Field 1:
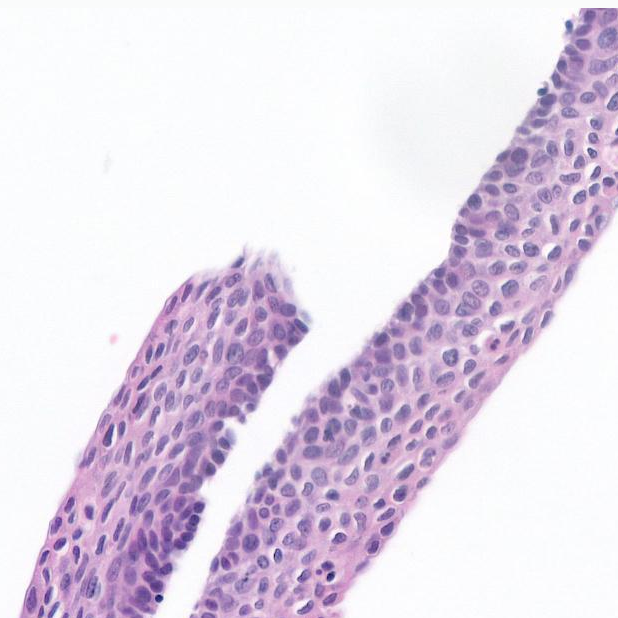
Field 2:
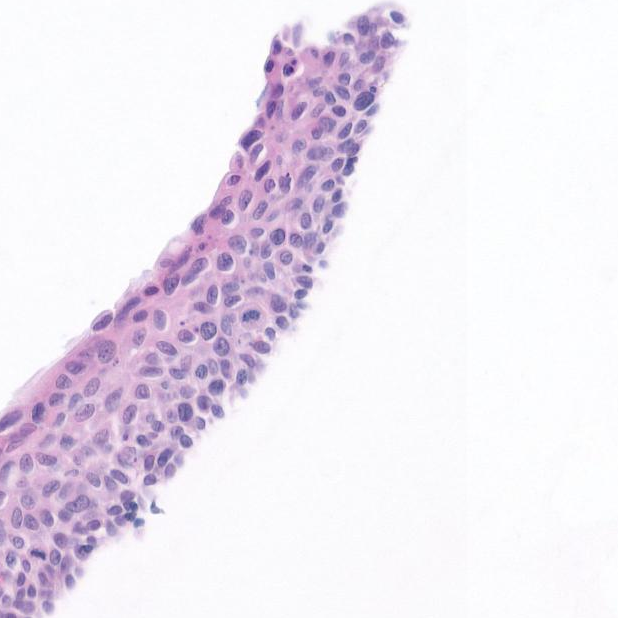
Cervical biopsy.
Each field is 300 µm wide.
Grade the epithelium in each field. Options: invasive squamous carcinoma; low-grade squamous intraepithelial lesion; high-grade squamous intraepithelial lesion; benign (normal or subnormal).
Field 1: high-grade squamous intraepithelial lesion.
Field 2: high-grade squamous intraepithelial lesion.